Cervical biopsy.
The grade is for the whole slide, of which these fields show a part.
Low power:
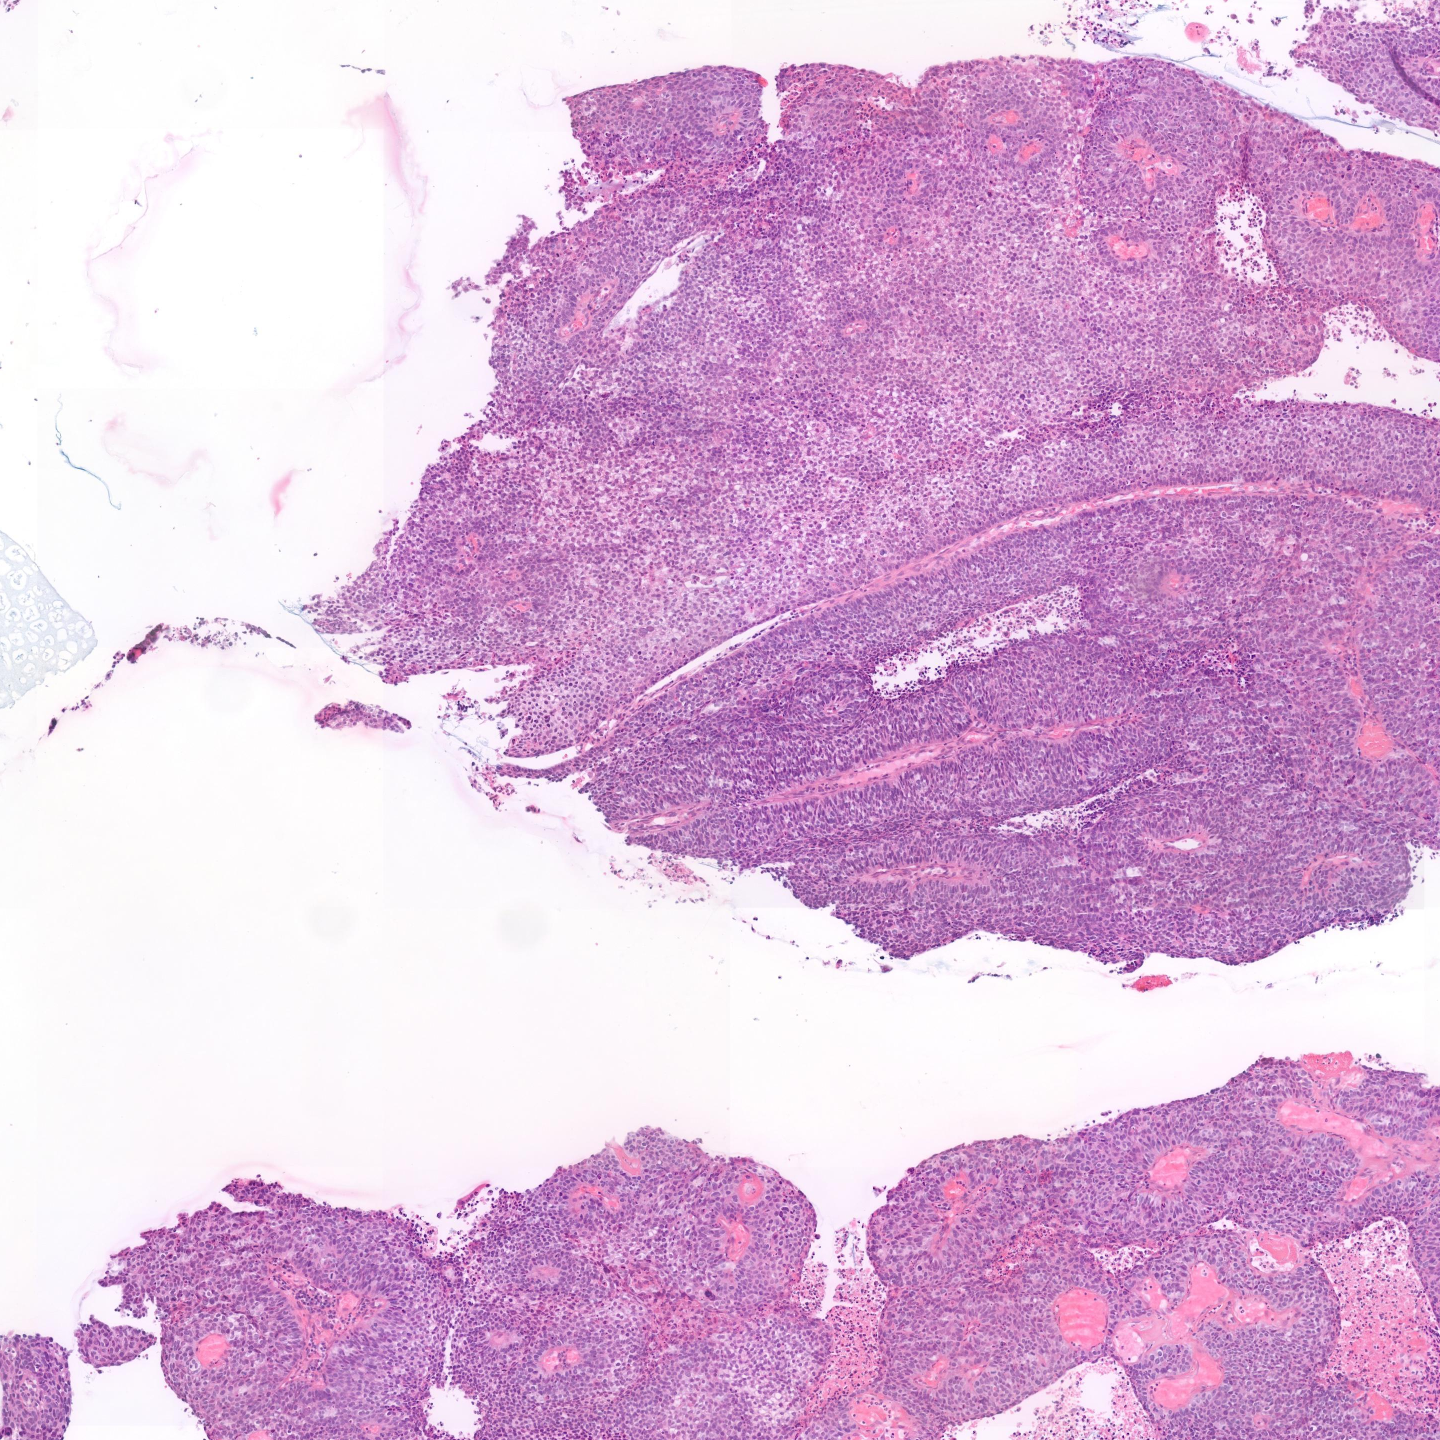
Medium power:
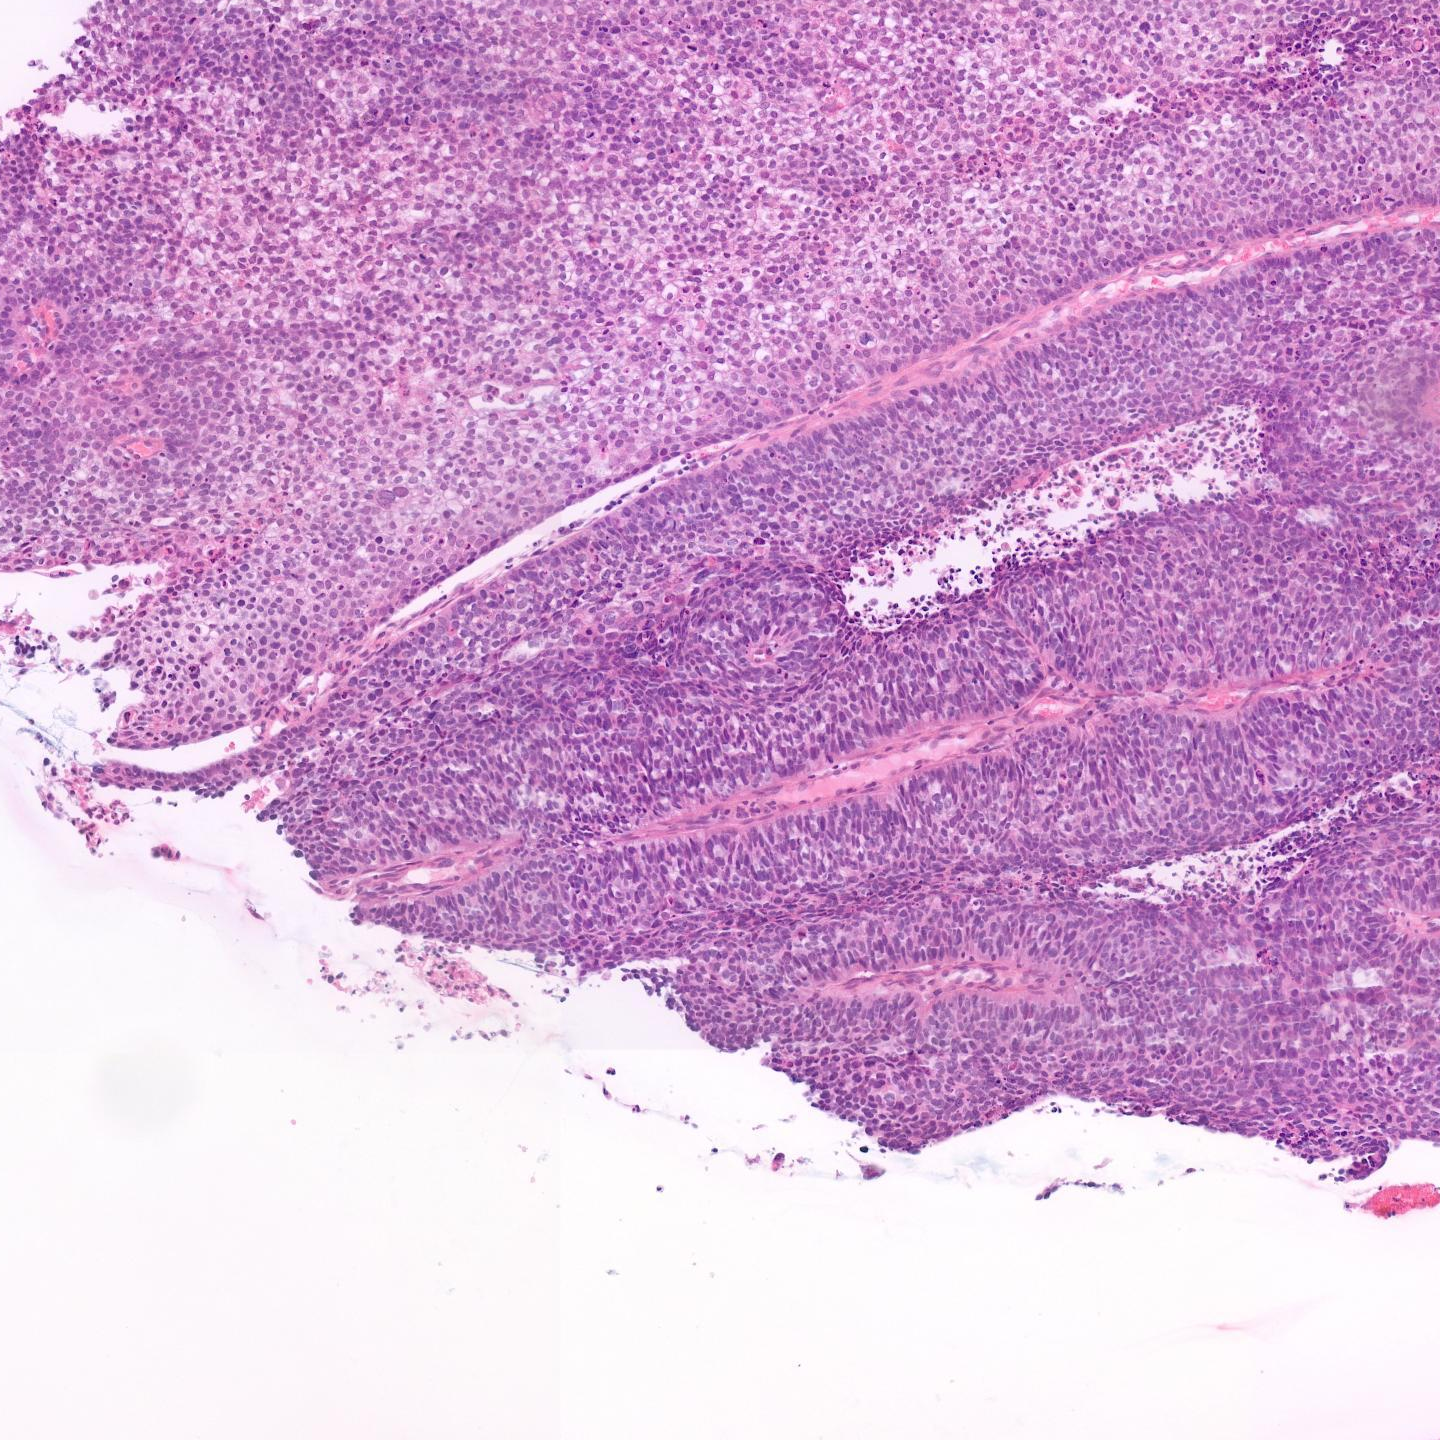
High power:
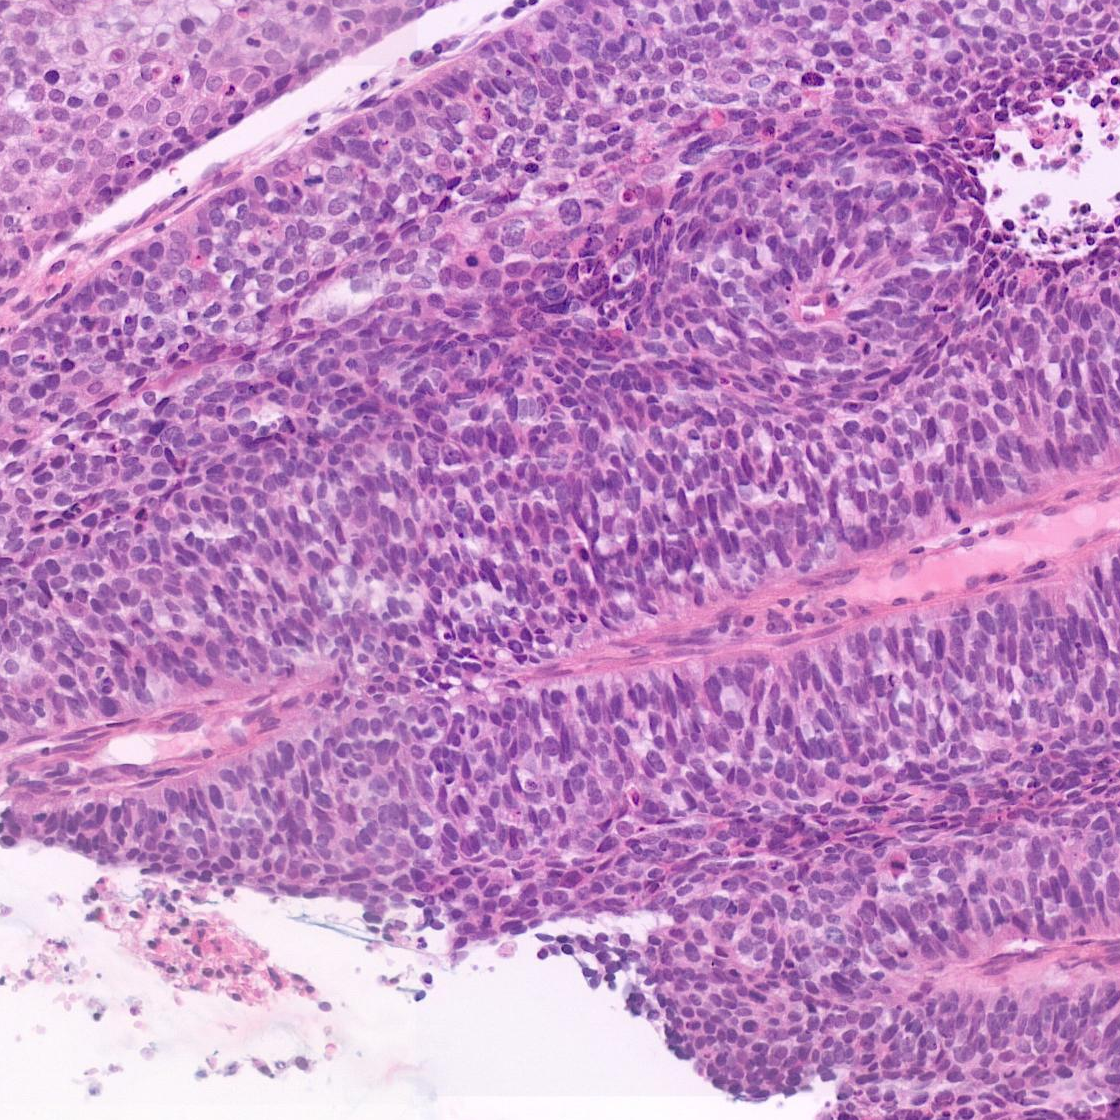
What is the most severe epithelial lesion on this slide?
Invasive cancer (squamous carcinoma).